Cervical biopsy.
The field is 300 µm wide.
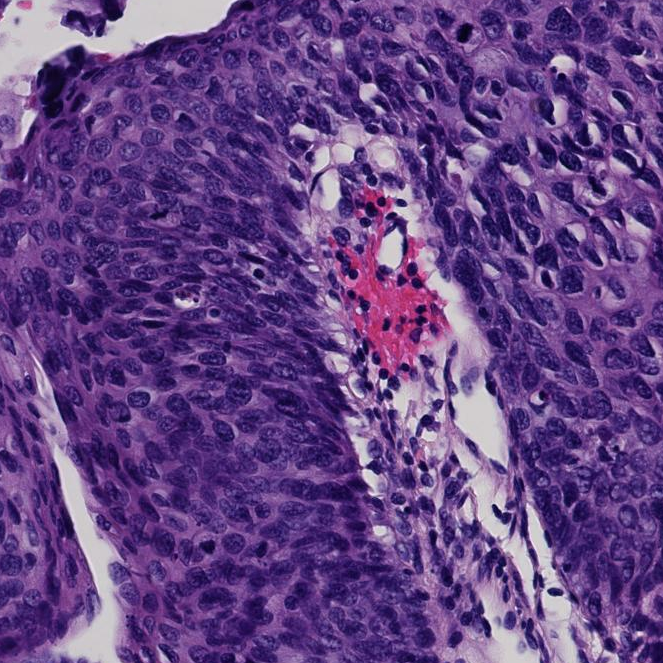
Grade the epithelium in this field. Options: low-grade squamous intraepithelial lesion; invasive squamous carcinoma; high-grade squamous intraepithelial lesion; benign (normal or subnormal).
High-grade squamous intraepithelial lesion.